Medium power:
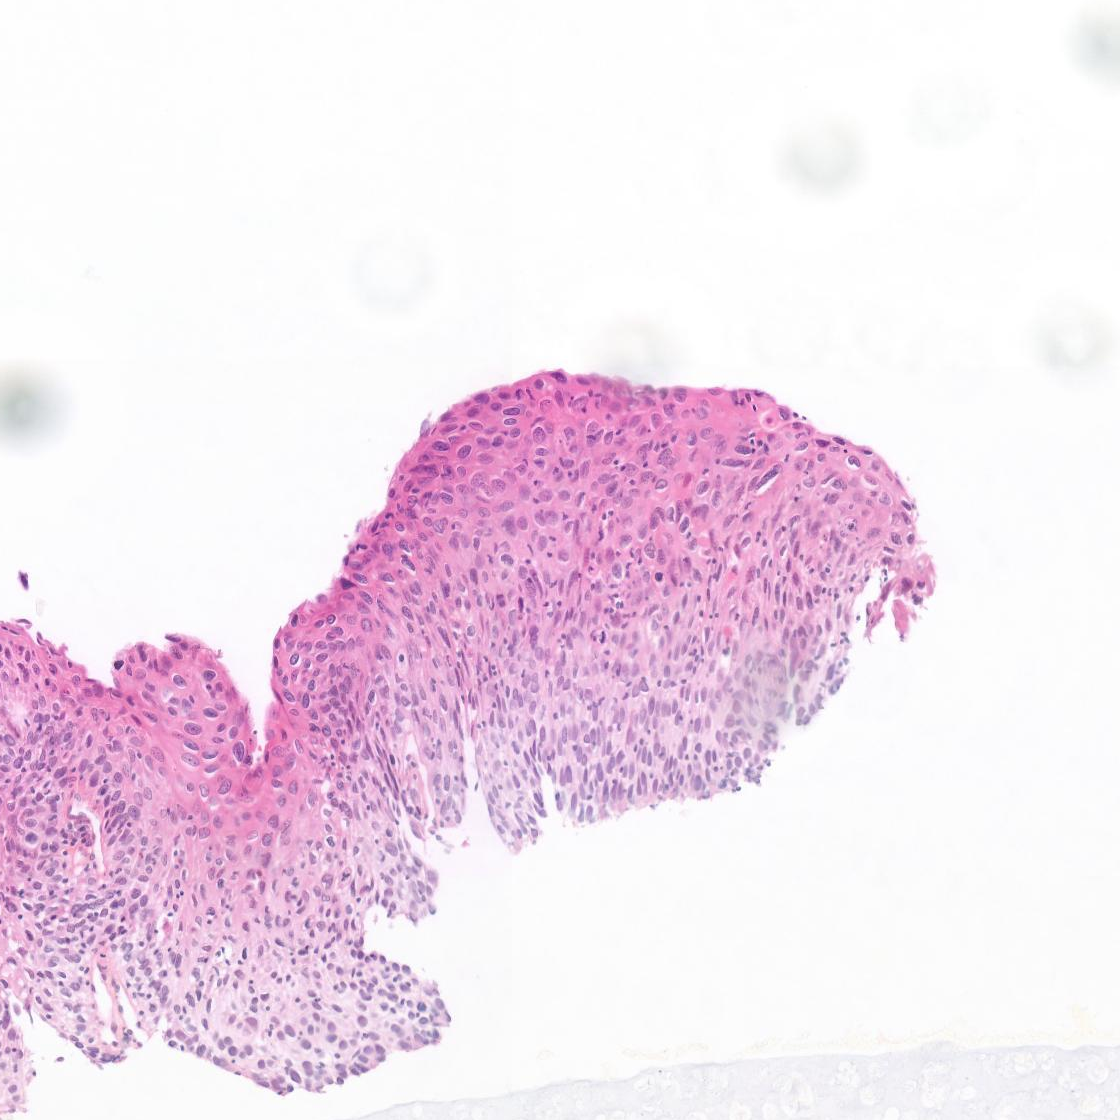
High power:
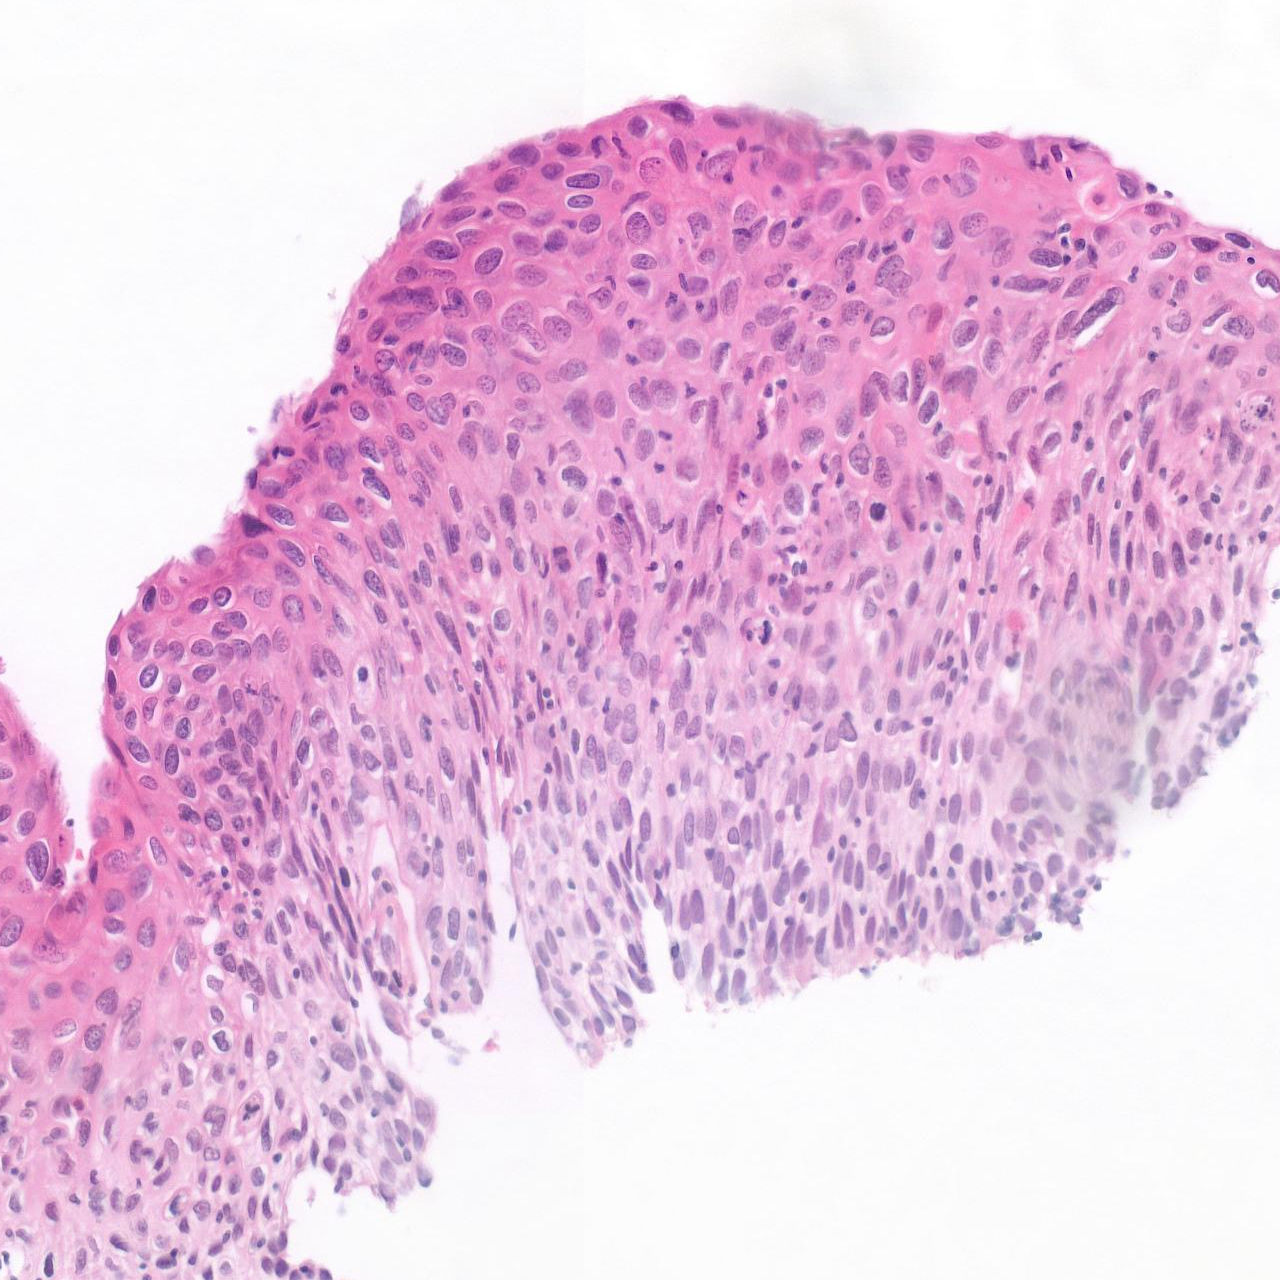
Cervical biopsy.
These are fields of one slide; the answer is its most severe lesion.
Most severe finding on the slide: high-grade squamous intraepithelial lesion.